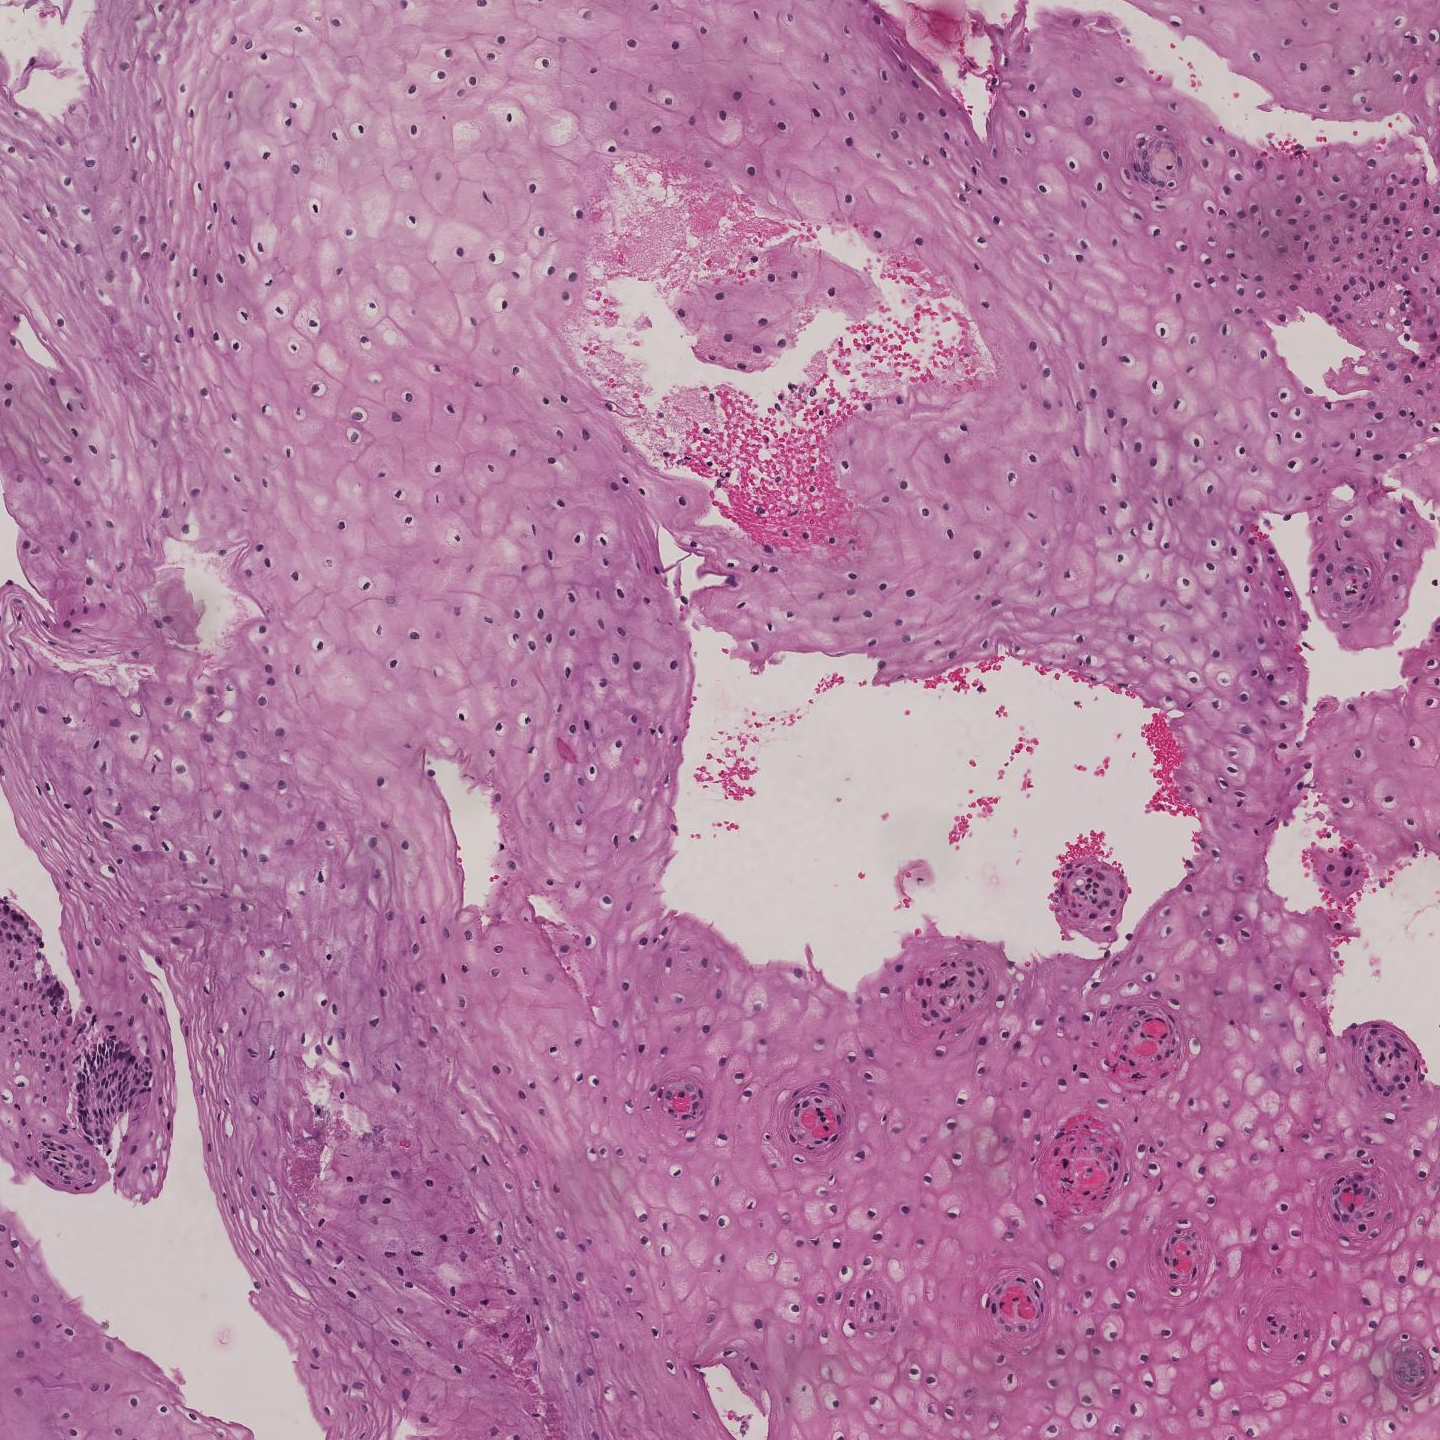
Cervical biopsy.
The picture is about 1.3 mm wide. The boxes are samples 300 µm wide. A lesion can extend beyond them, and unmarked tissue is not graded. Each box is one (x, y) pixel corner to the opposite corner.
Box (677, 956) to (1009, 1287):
Benign.